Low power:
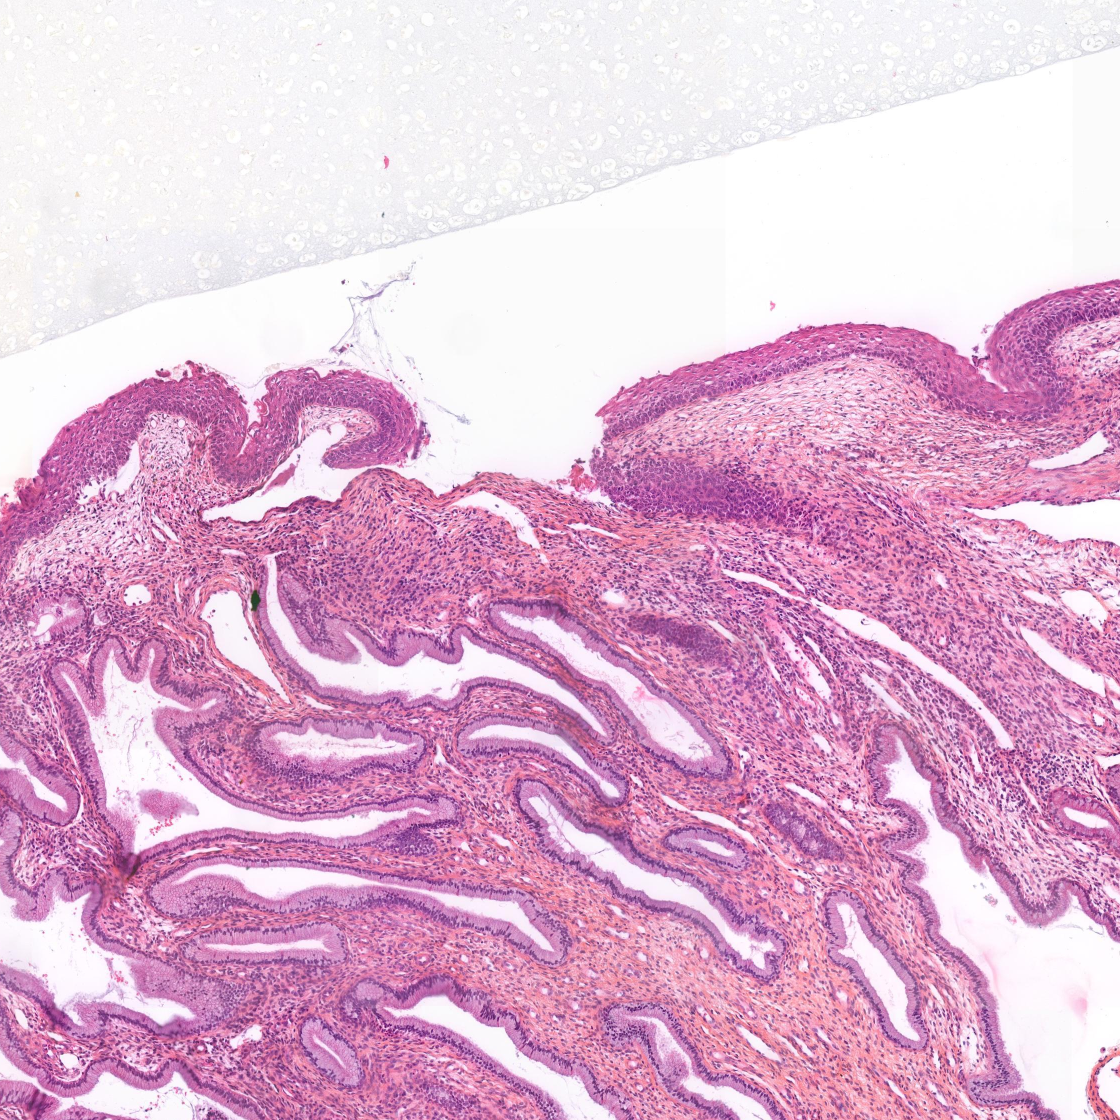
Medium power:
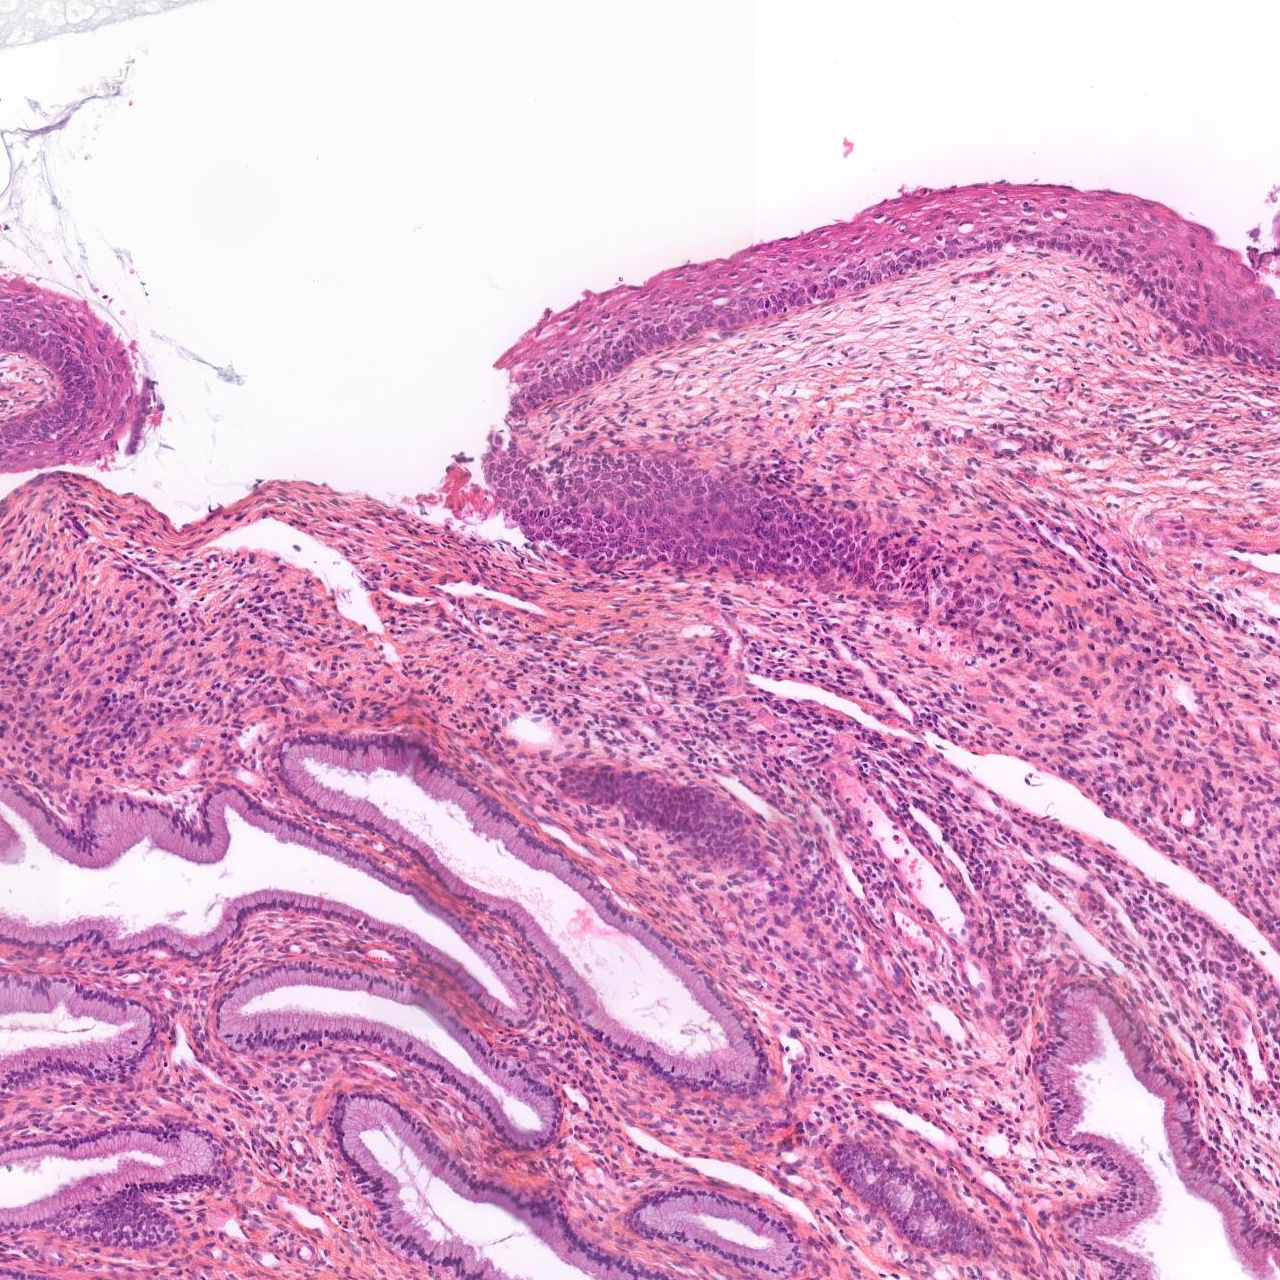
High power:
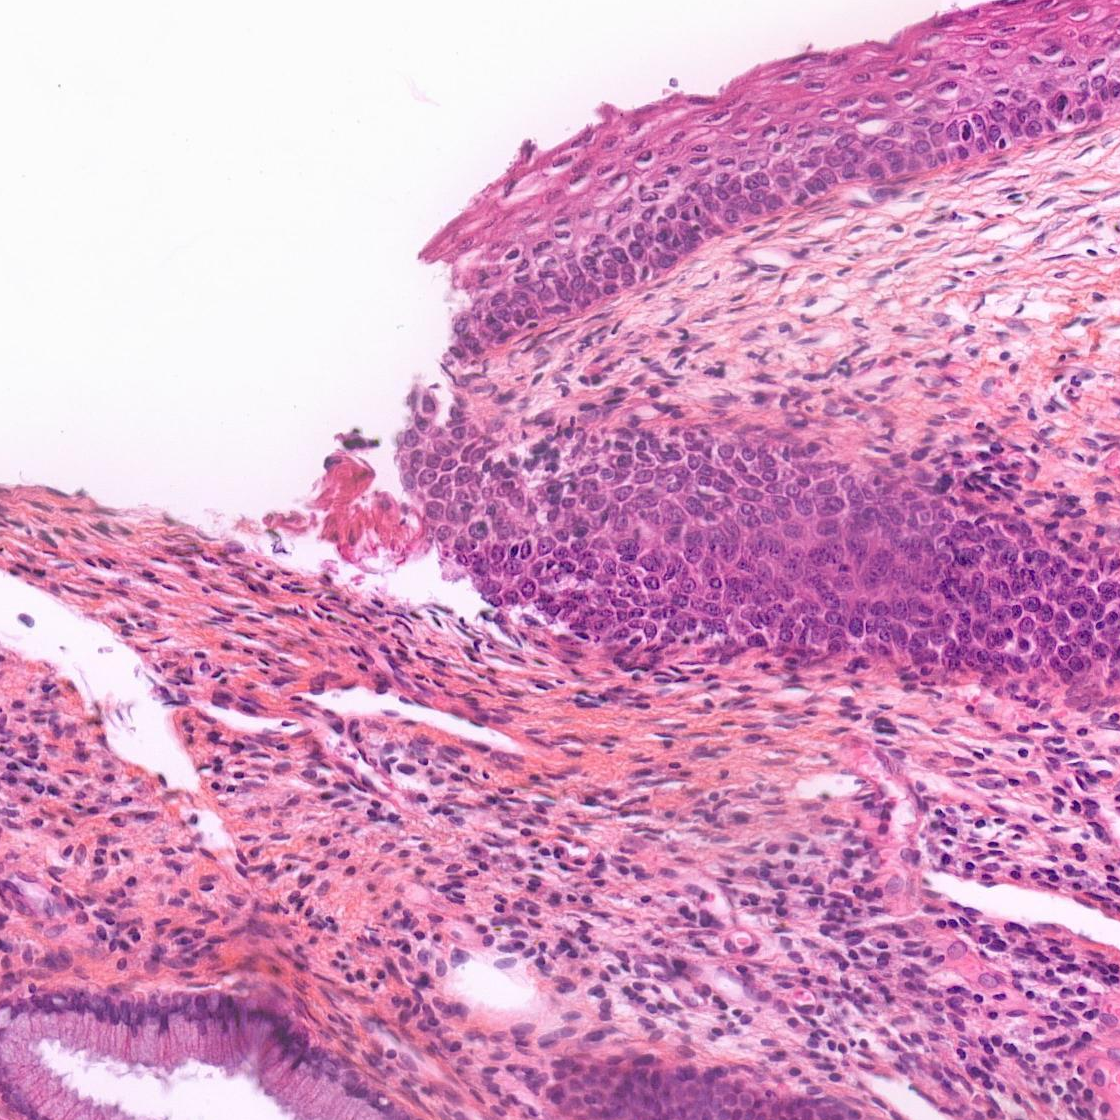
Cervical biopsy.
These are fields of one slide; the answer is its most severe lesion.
Most severe finding on the slide: high-grade squamous intraepithelial lesion.